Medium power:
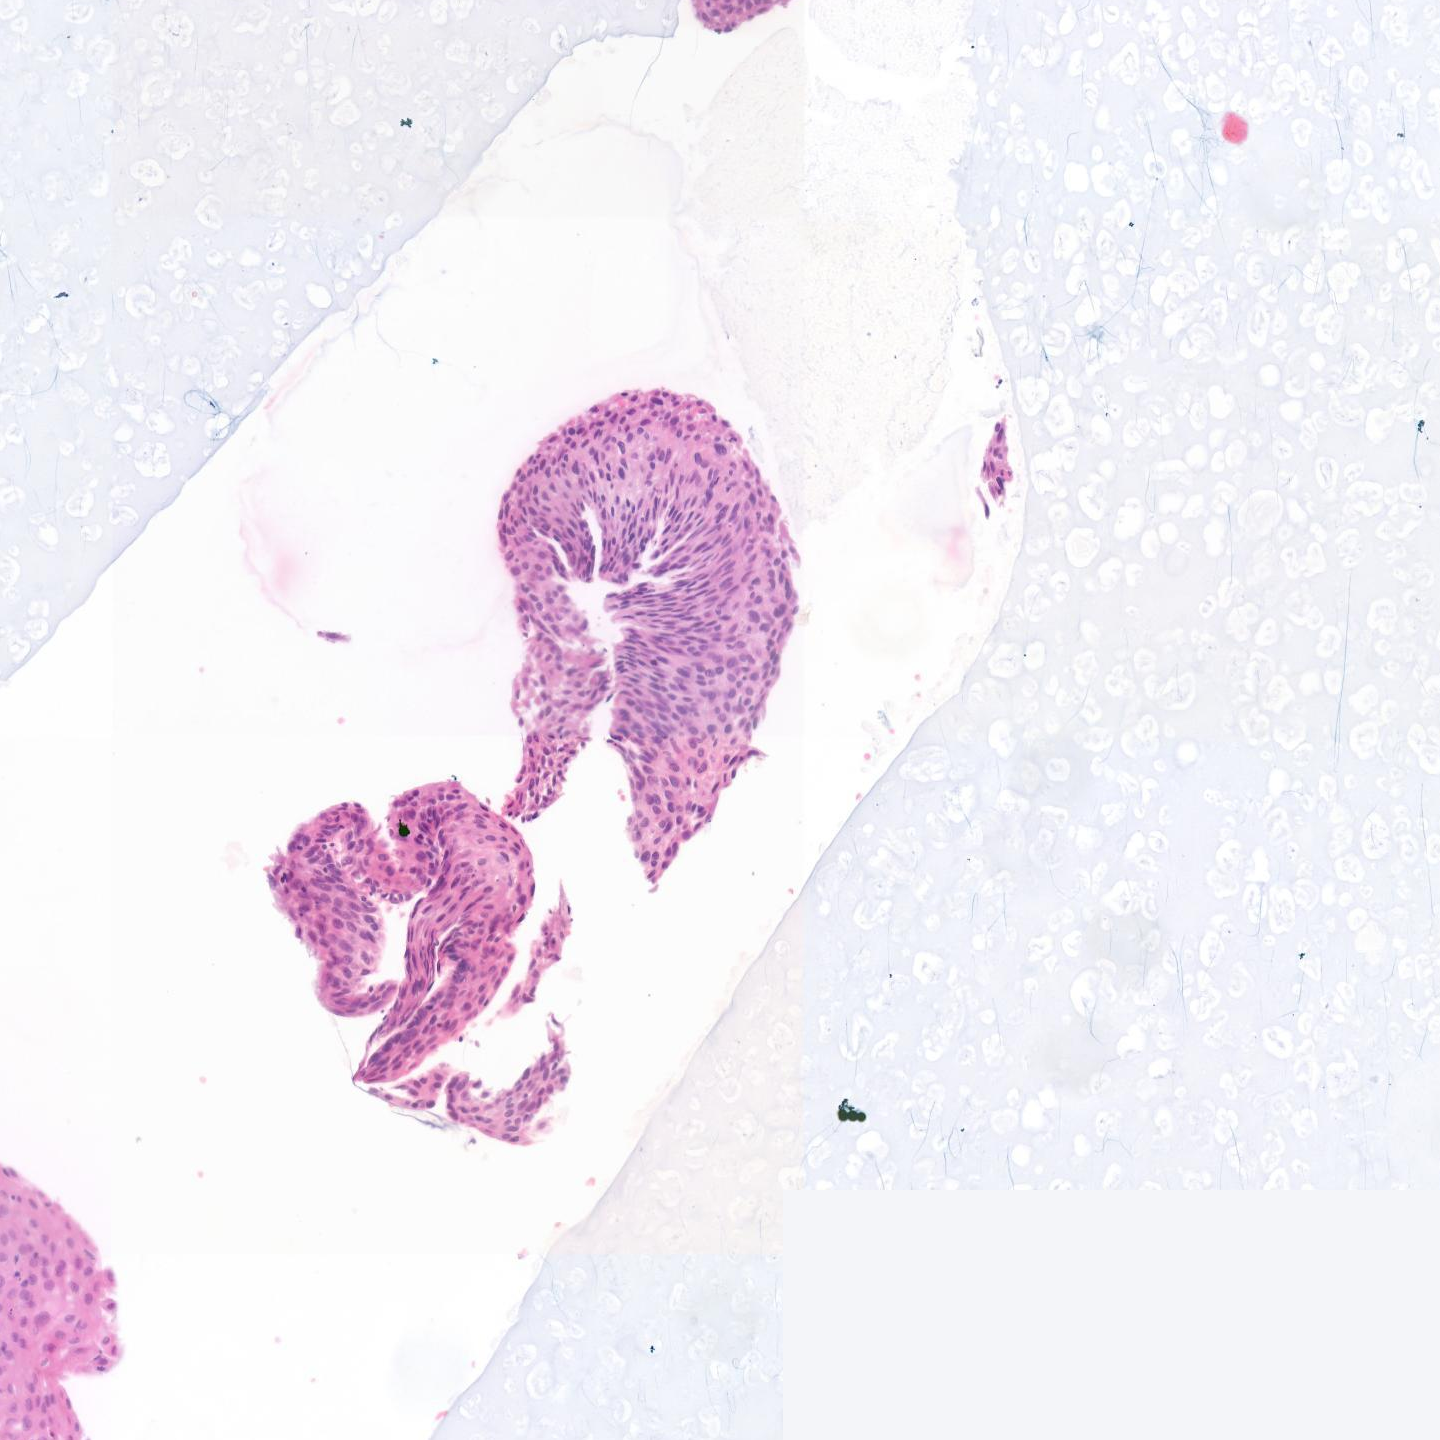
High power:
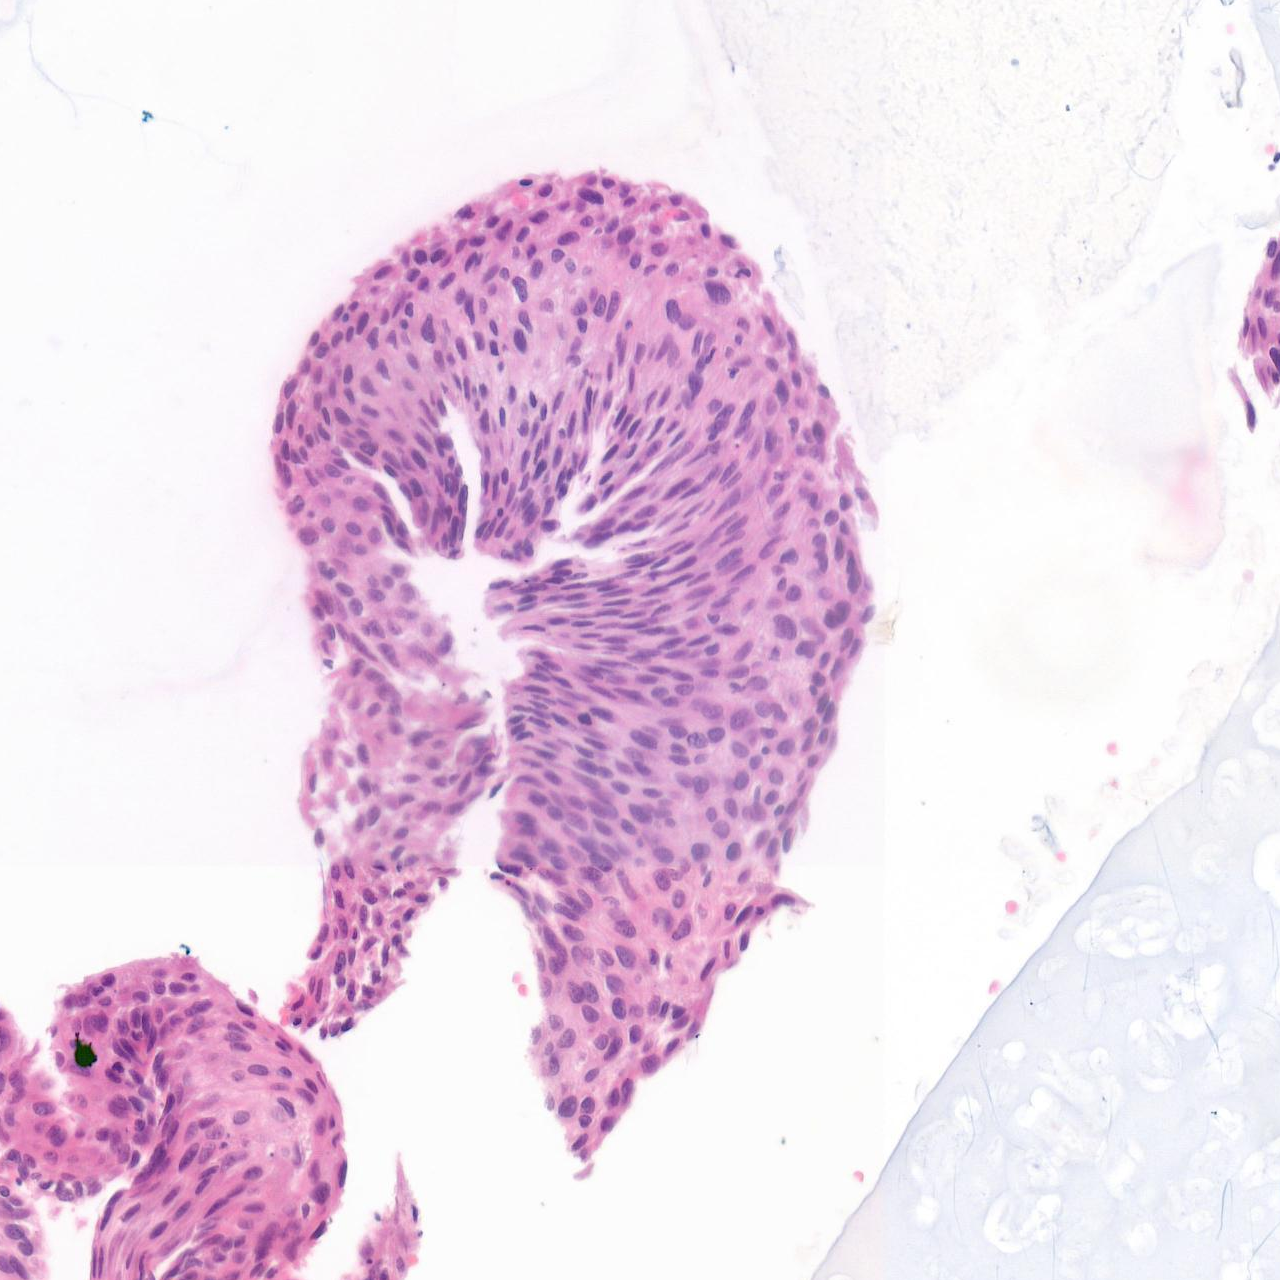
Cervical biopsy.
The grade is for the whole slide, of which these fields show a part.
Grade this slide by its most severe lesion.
Slide grade: HSIL (high-grade squamous intraepithelial lesion).